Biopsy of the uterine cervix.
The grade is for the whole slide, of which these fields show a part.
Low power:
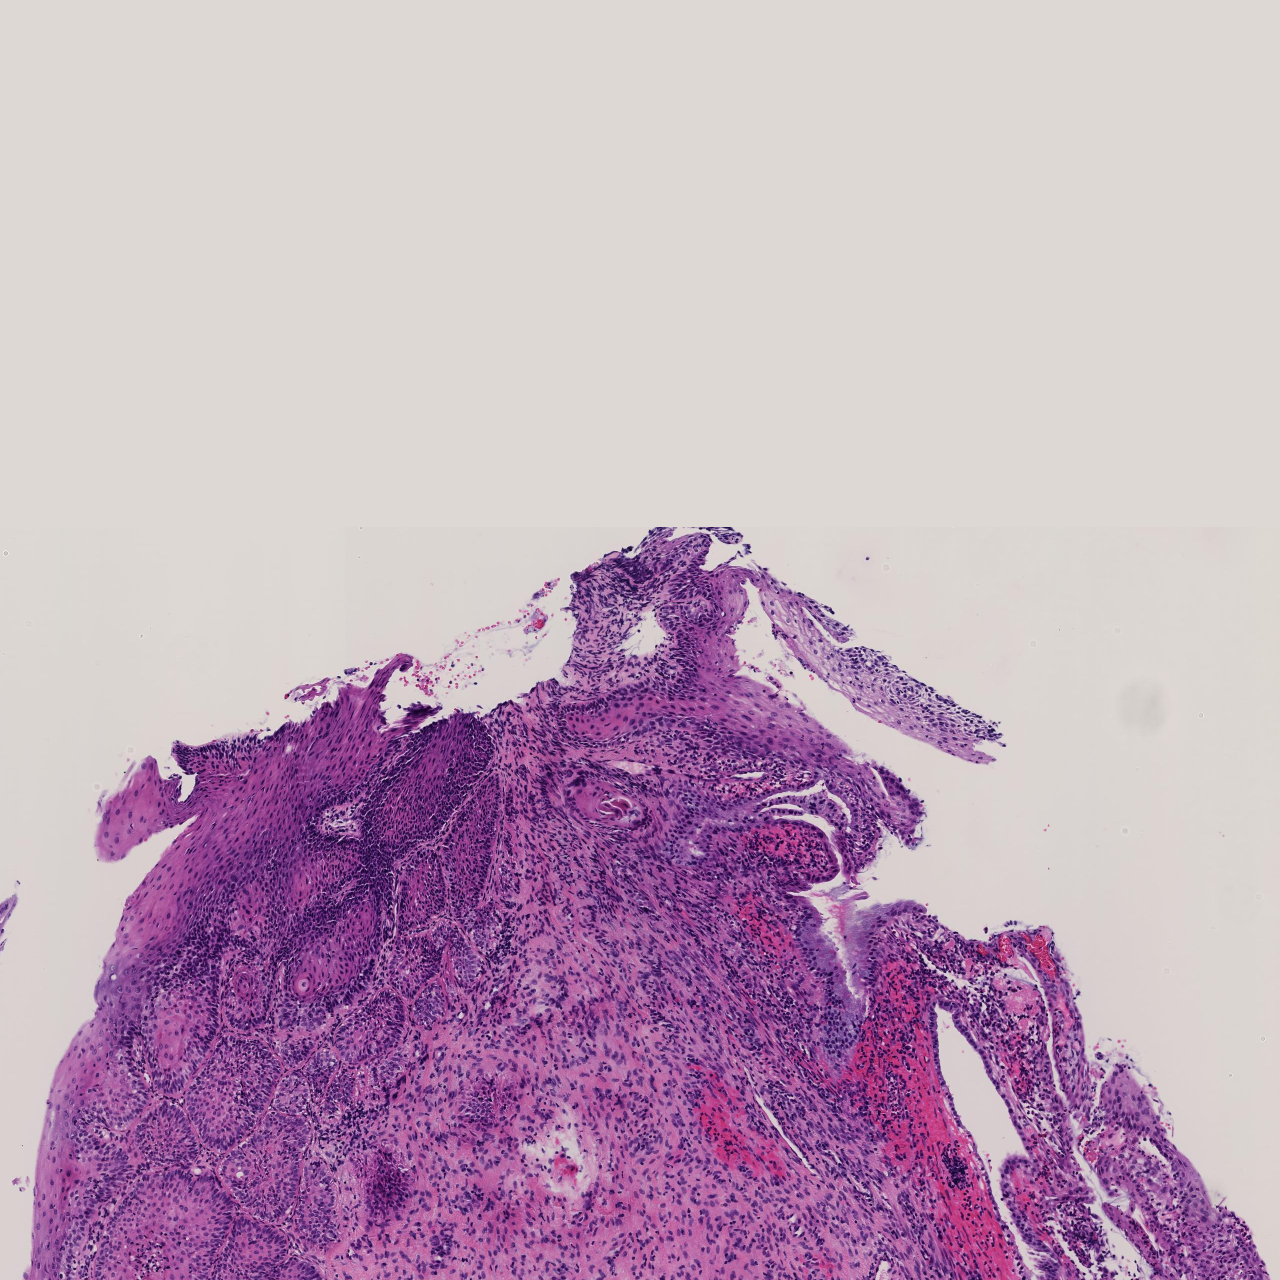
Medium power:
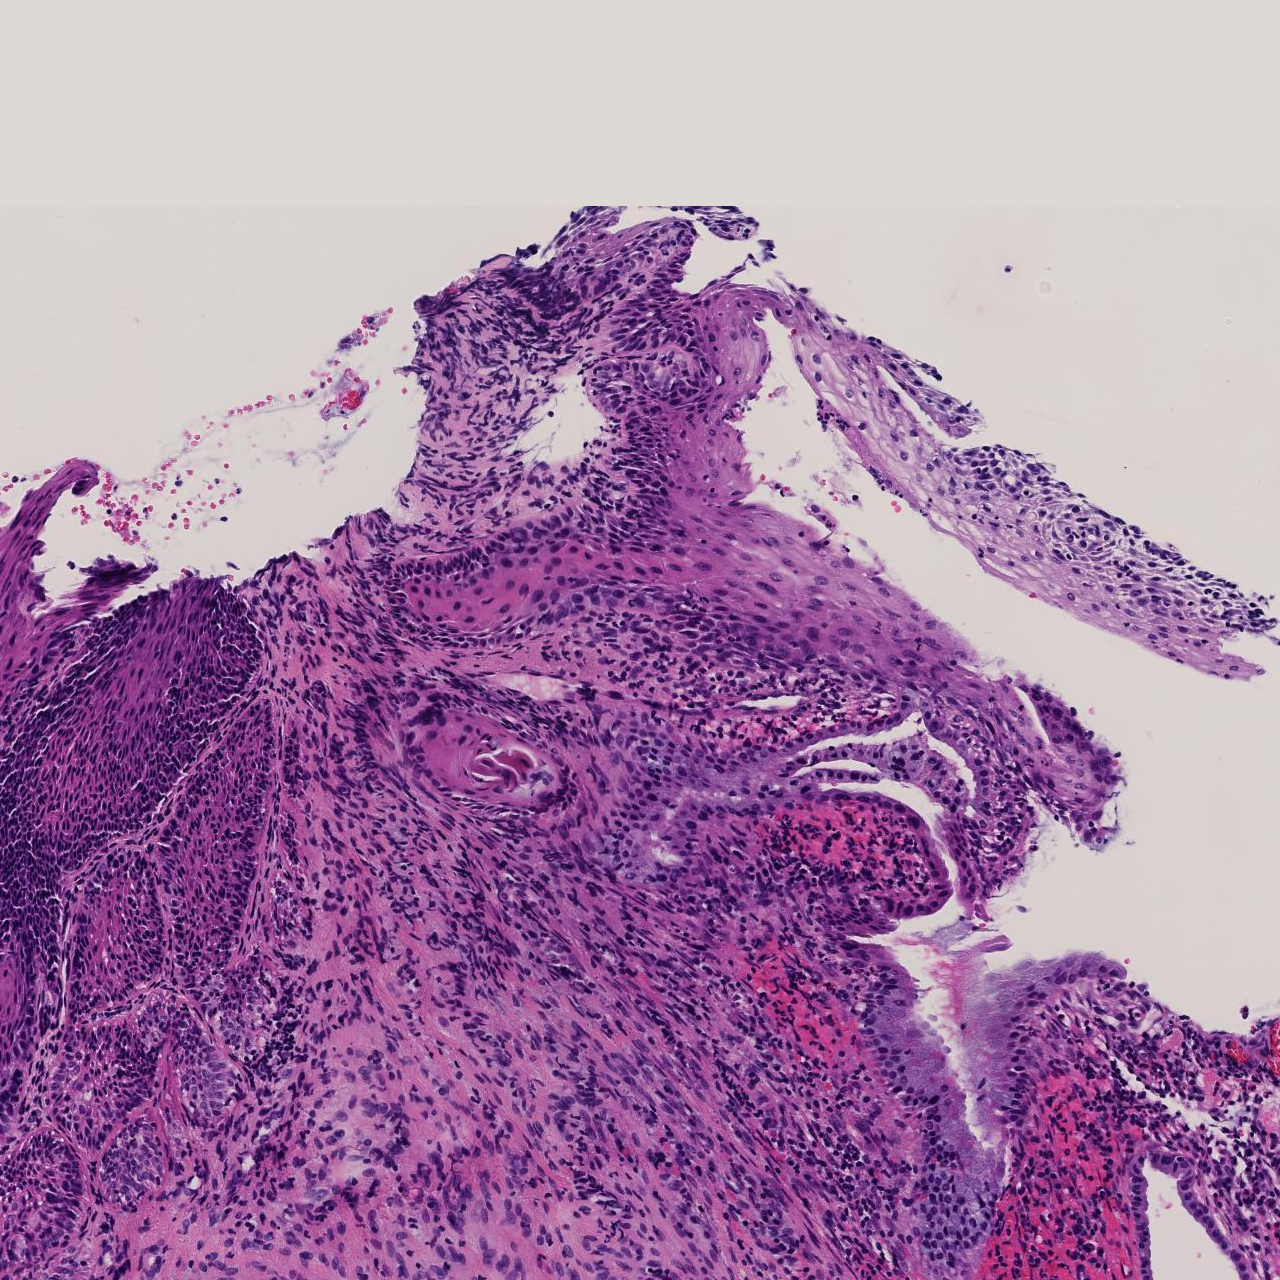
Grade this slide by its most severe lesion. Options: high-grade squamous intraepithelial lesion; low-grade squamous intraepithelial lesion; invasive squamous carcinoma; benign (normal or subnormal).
Benign (normal or subnormal).